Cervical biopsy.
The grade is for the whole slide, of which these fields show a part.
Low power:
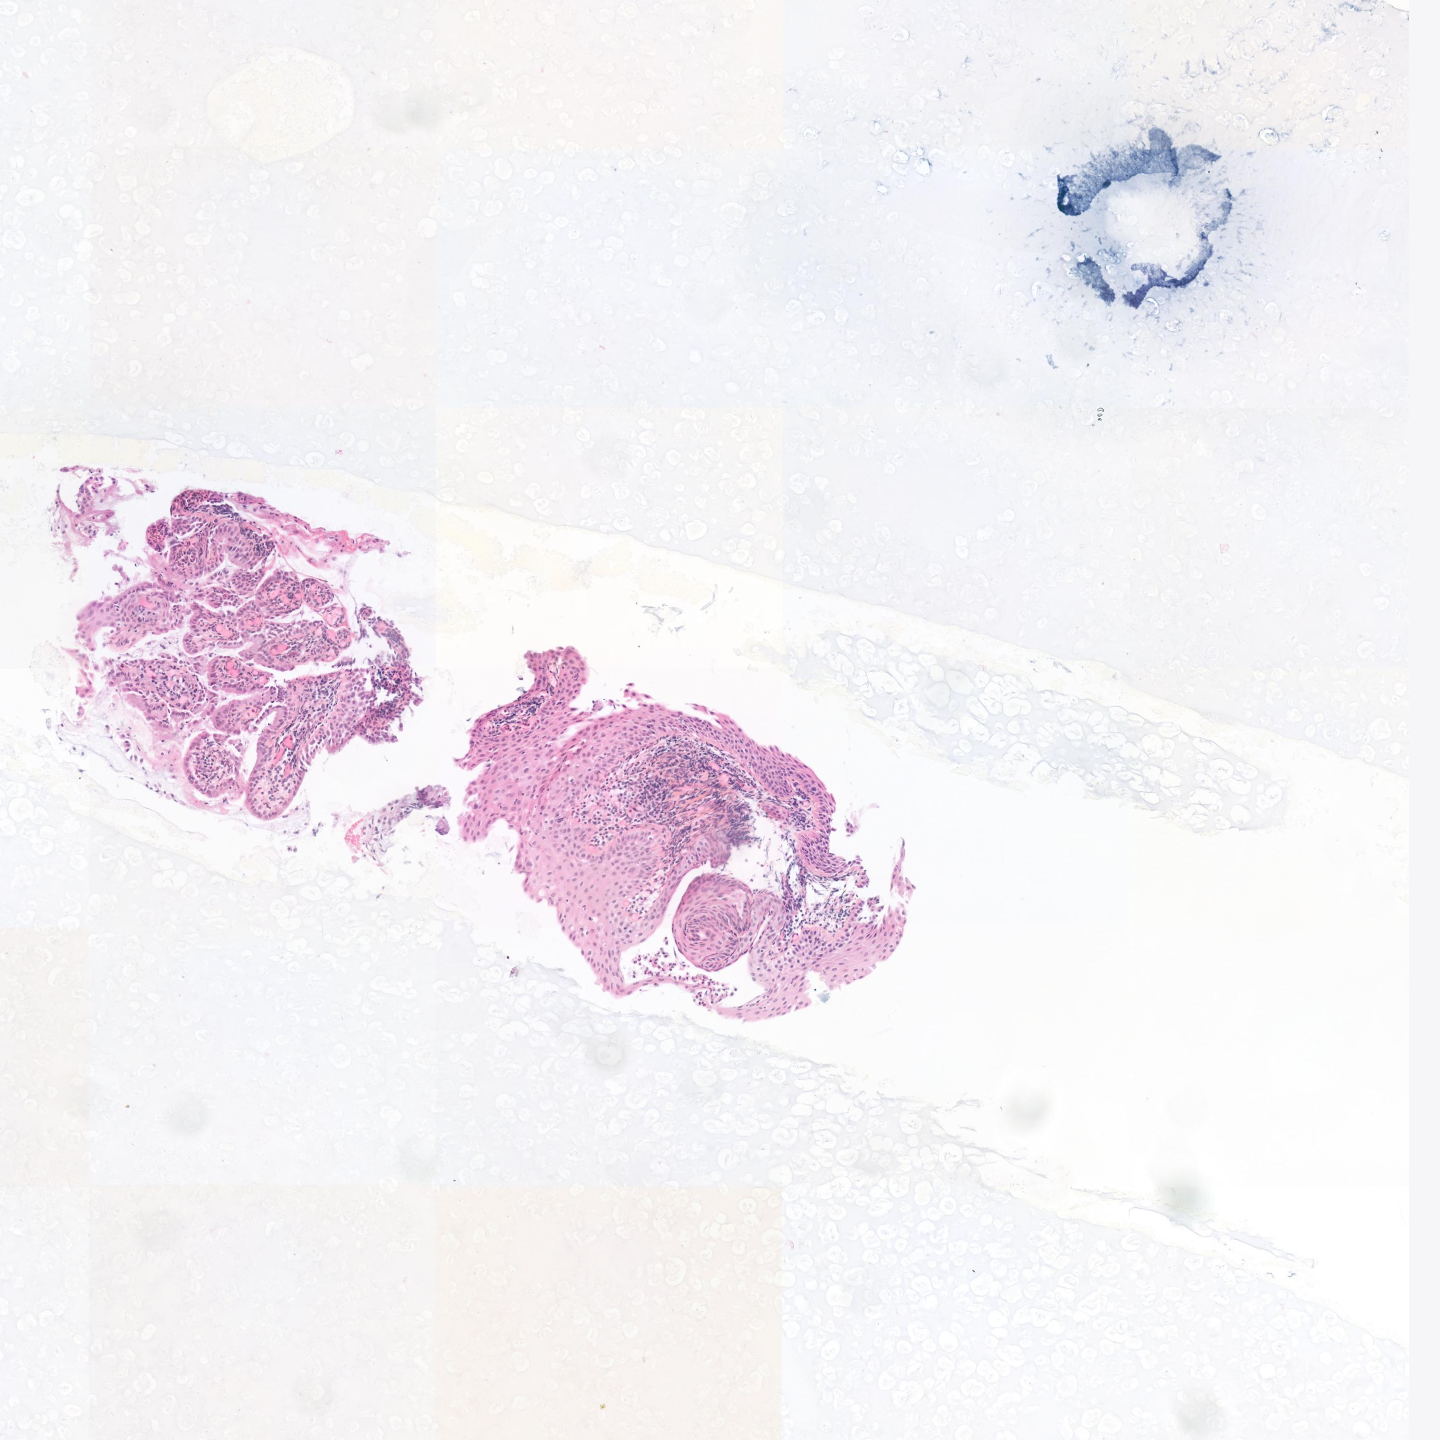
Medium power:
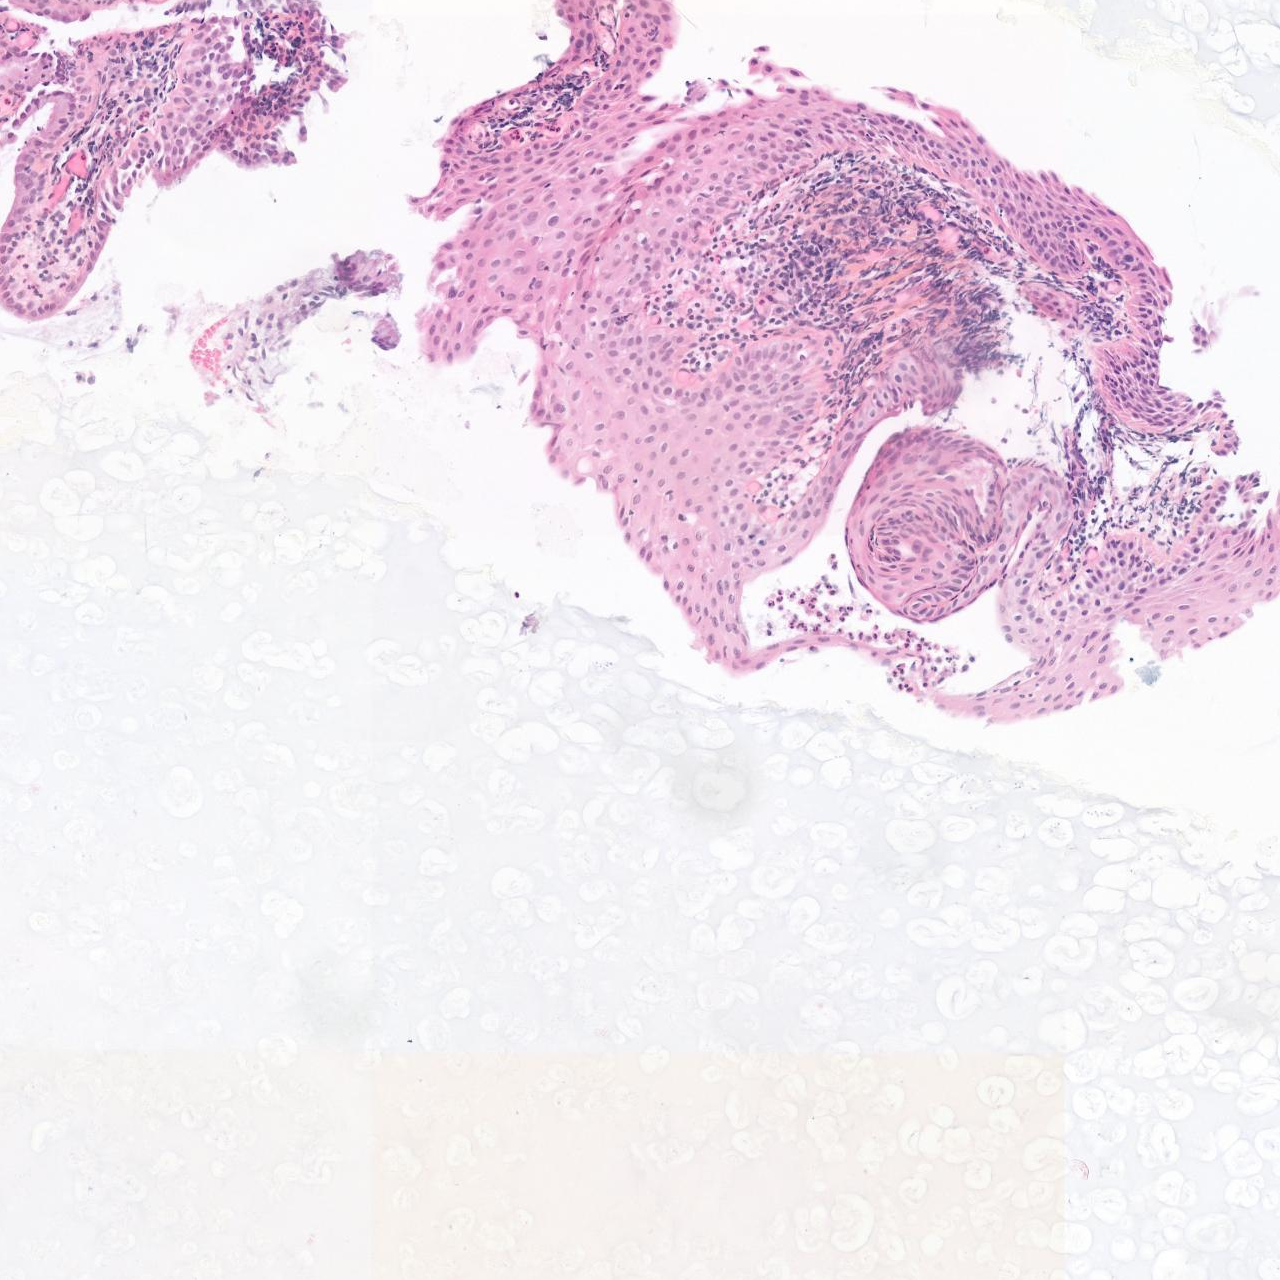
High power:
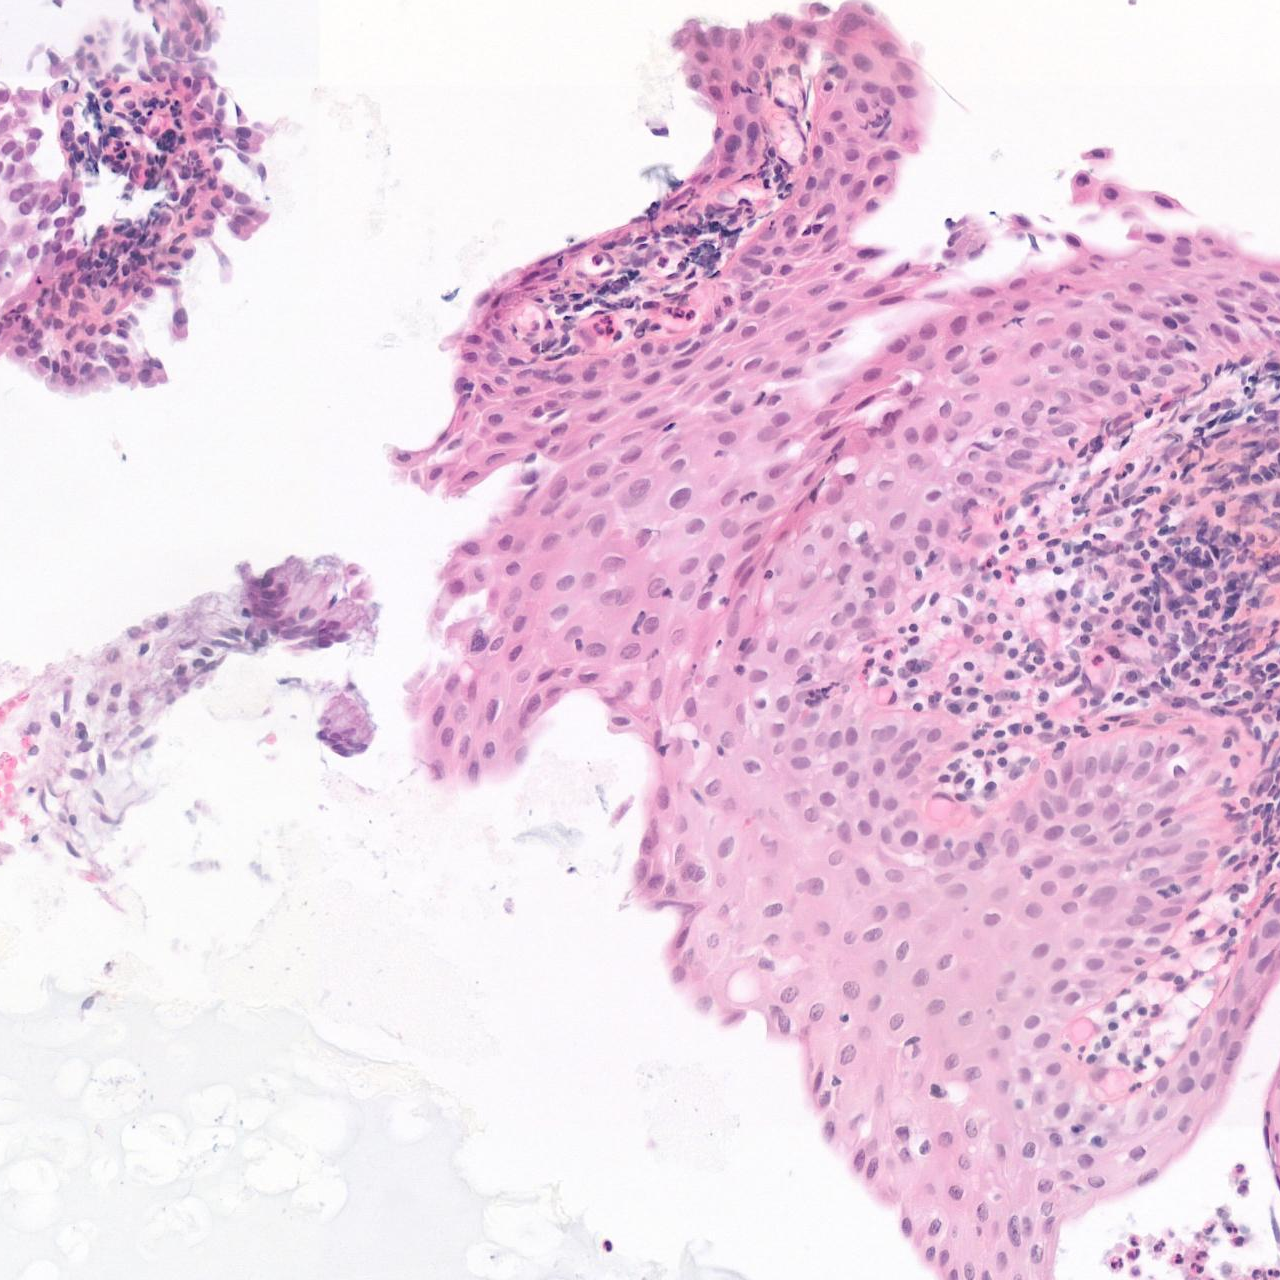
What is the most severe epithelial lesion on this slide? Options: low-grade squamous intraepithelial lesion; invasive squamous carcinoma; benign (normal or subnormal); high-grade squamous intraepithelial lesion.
Low-grade squamous intraepithelial lesion.